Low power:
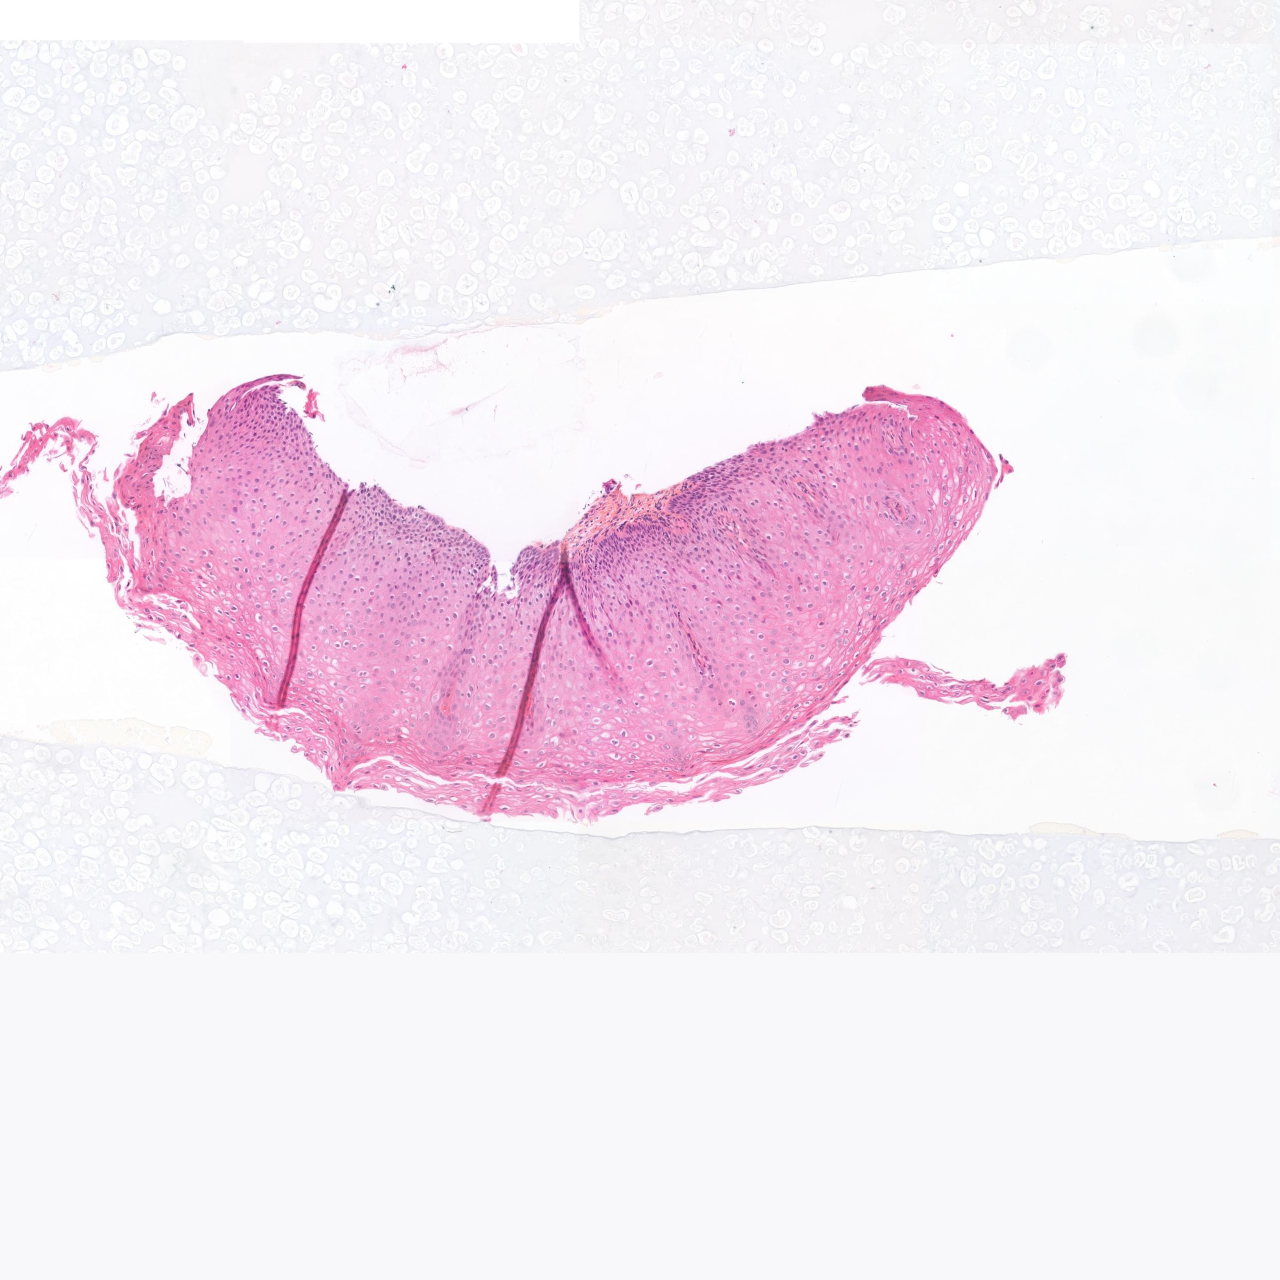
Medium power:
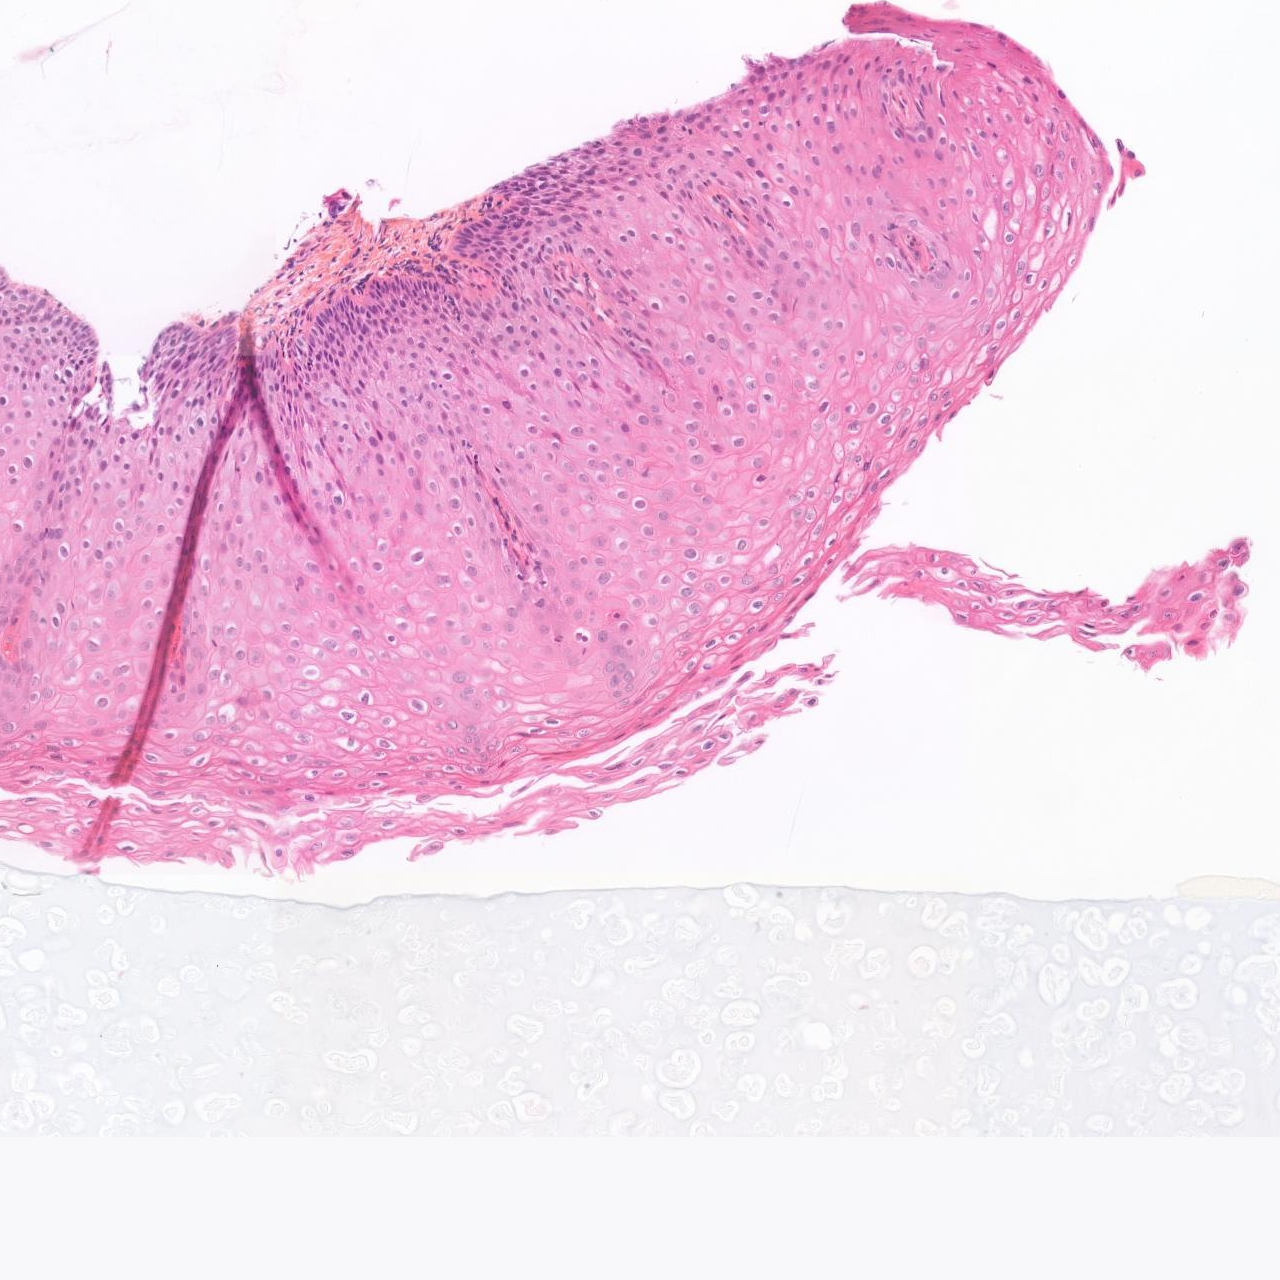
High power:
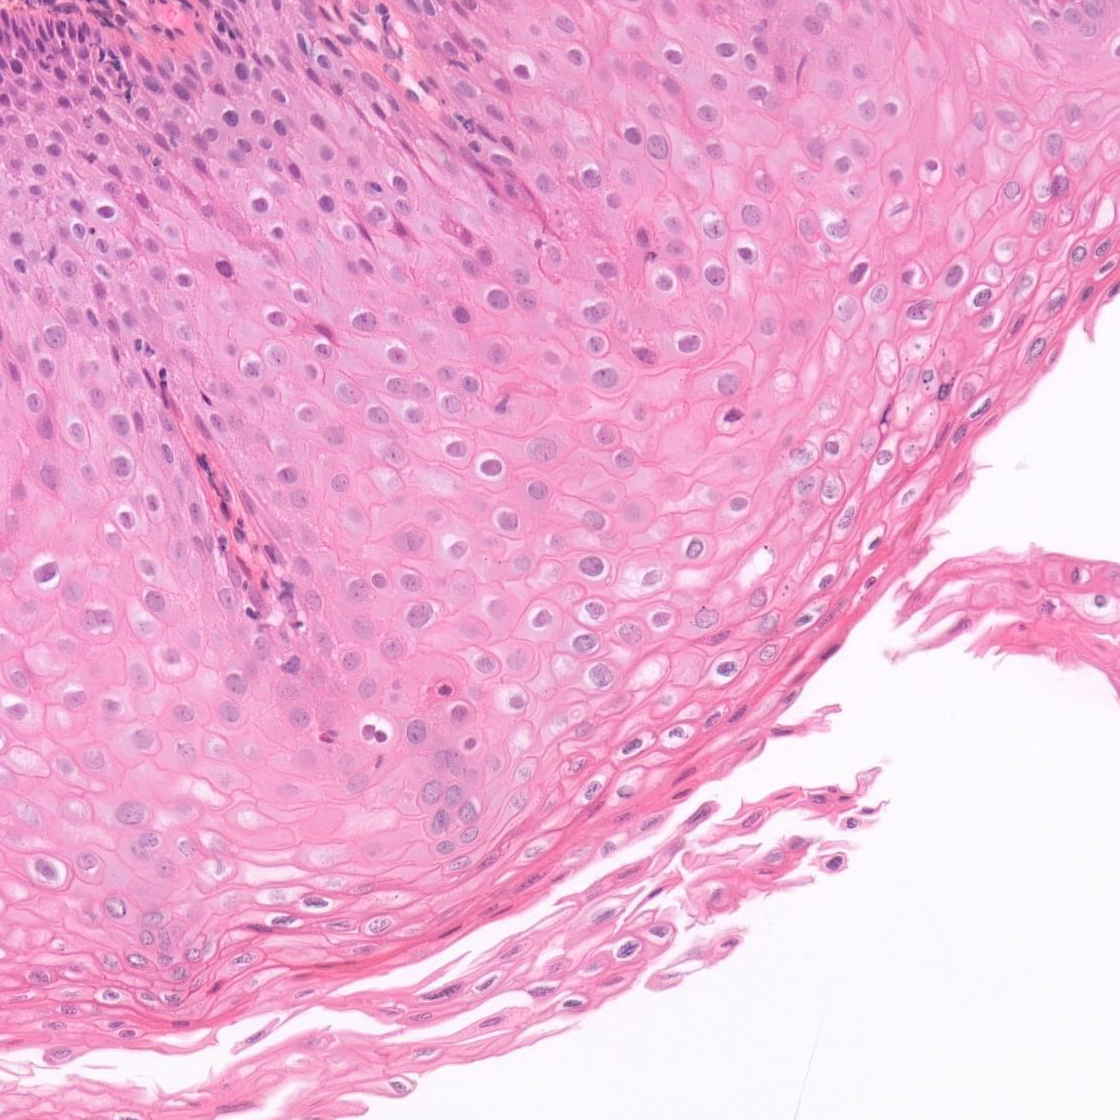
Cervical biopsy.
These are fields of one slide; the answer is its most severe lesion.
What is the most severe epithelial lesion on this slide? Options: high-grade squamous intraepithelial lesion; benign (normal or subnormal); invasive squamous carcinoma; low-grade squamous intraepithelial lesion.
Low-grade squamous intraepithelial lesion.